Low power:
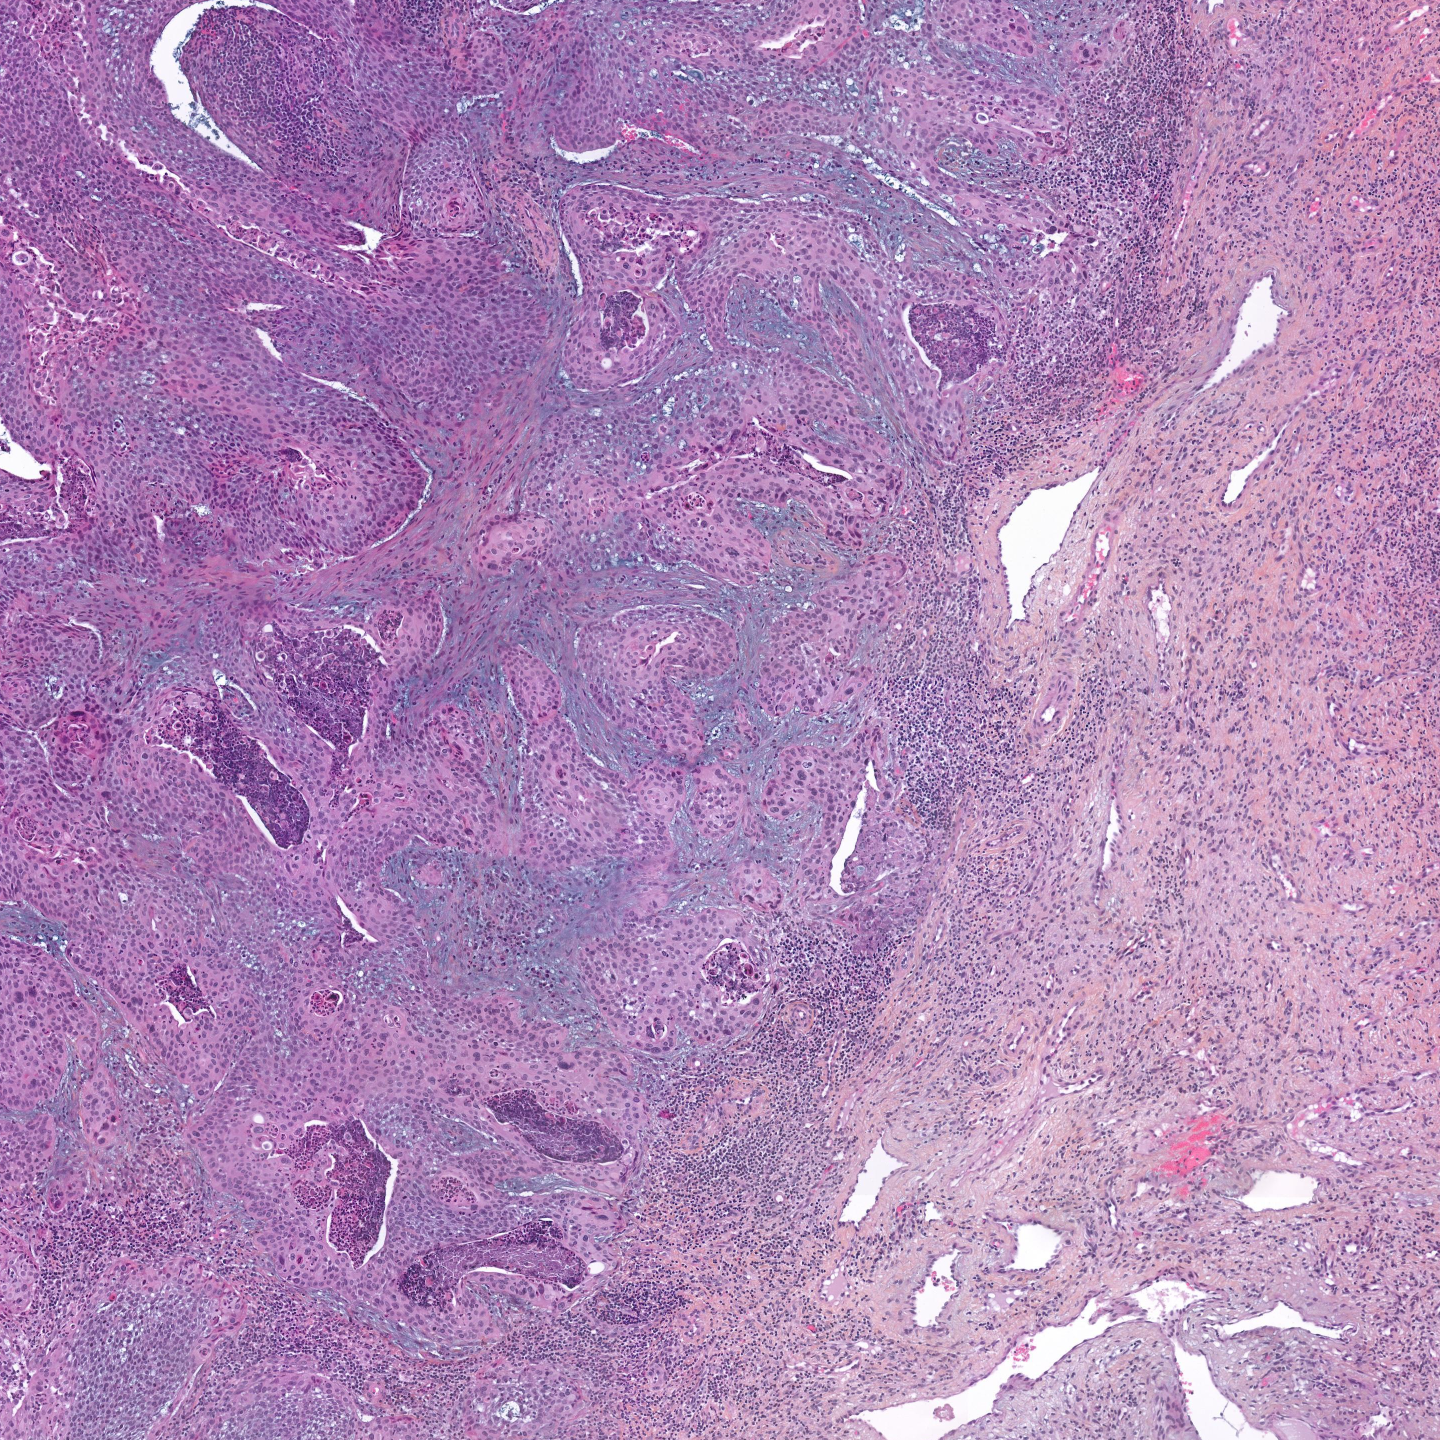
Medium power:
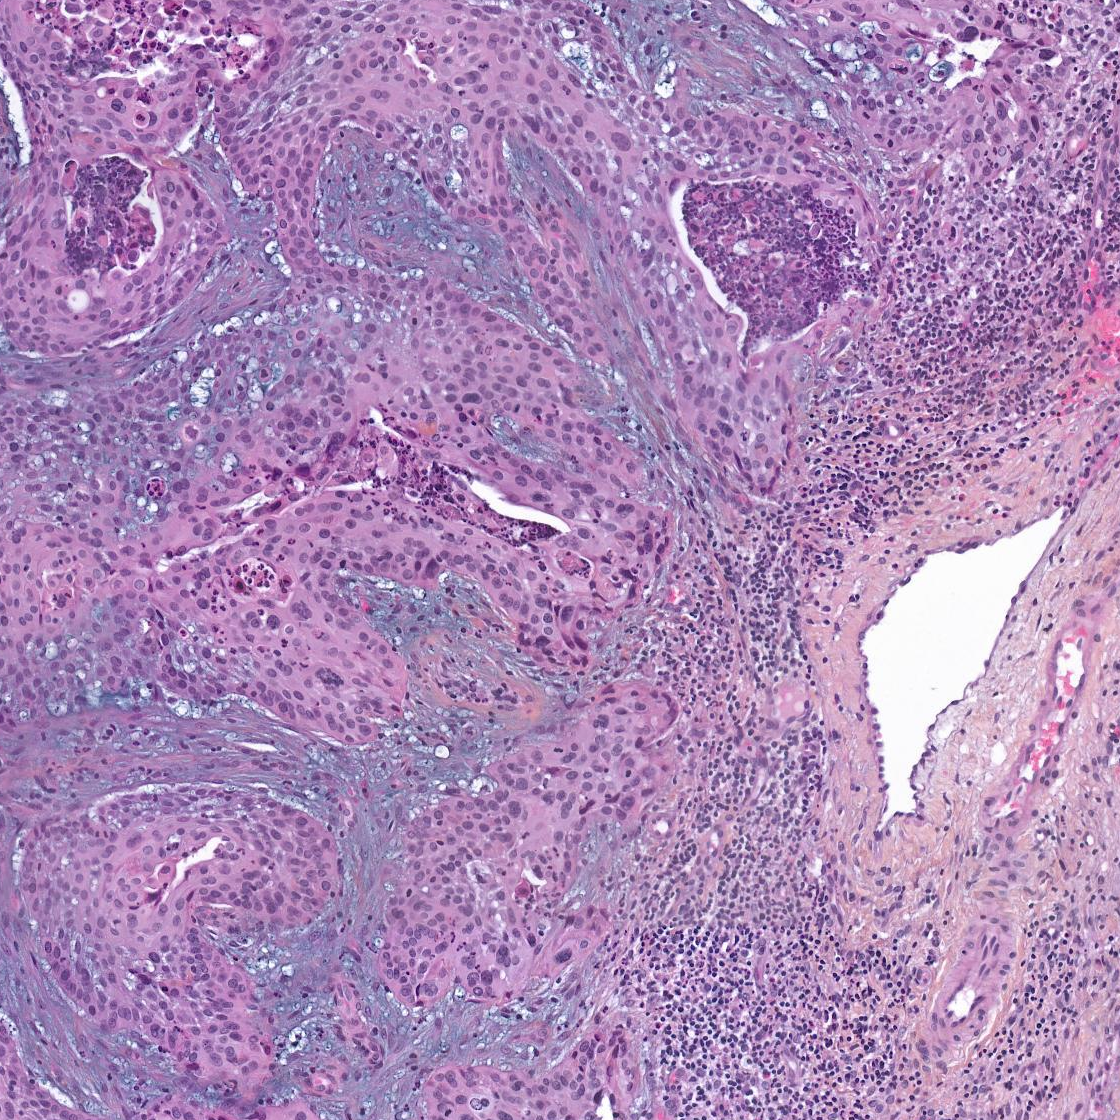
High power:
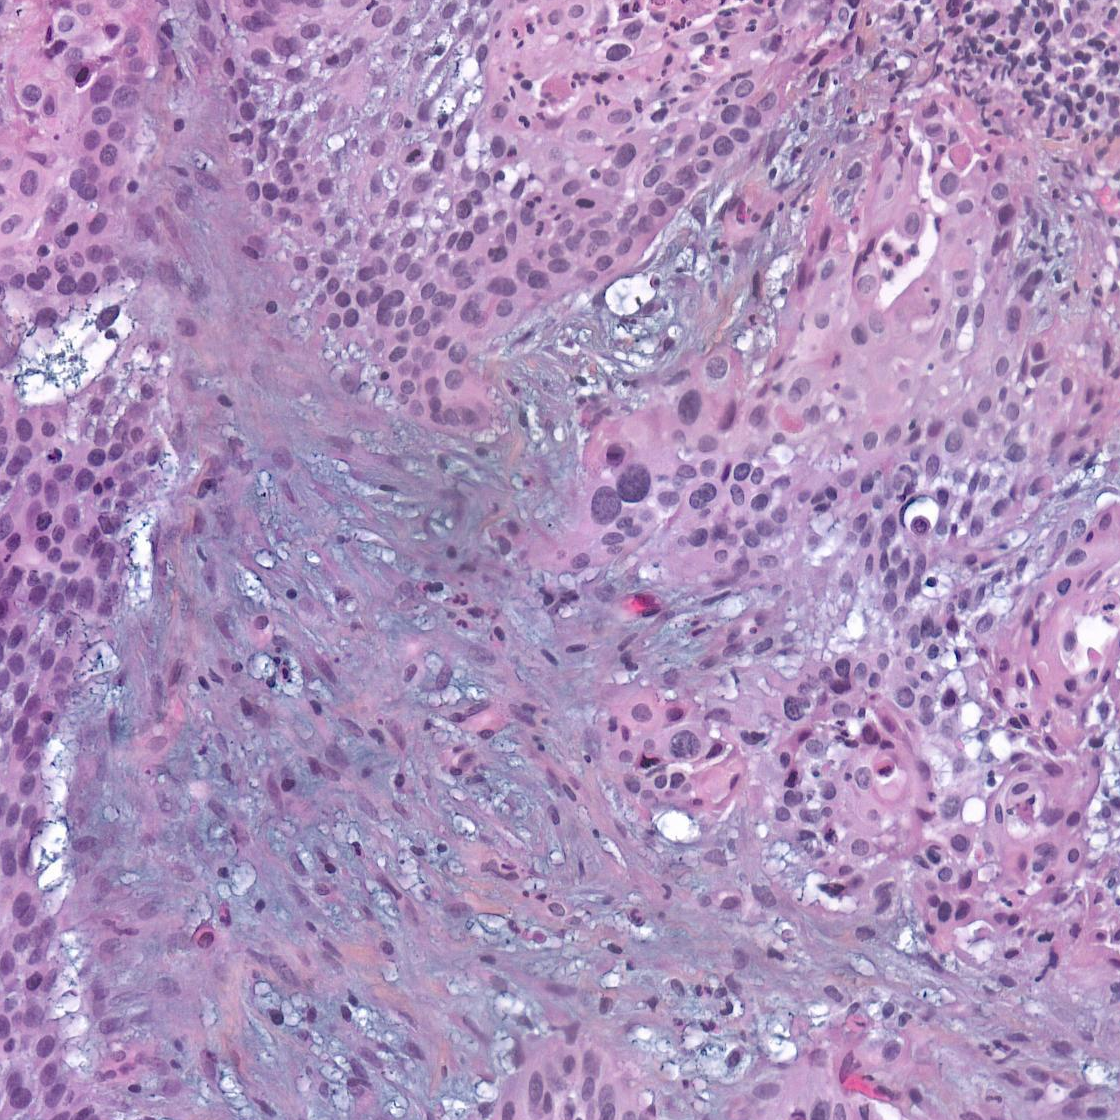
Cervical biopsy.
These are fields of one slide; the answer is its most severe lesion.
Most severe finding on the slide: invasive squamous carcinoma.